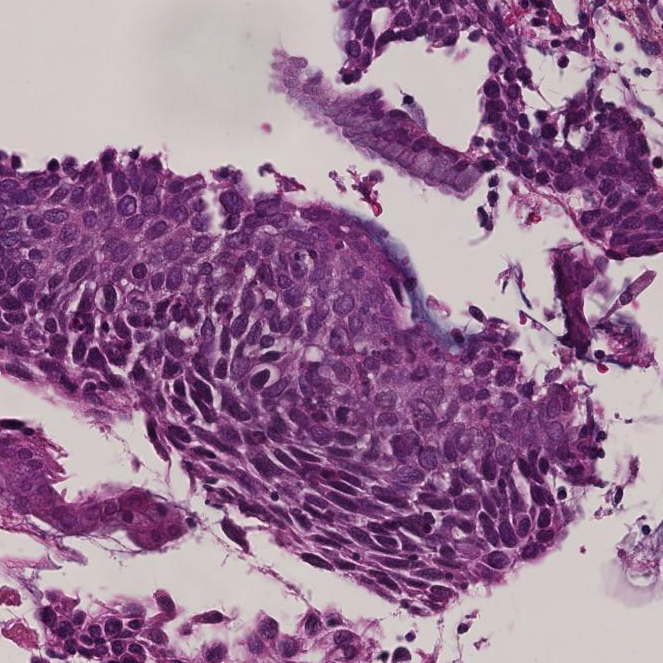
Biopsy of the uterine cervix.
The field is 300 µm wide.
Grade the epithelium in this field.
High-grade squamous intraepithelial lesion.